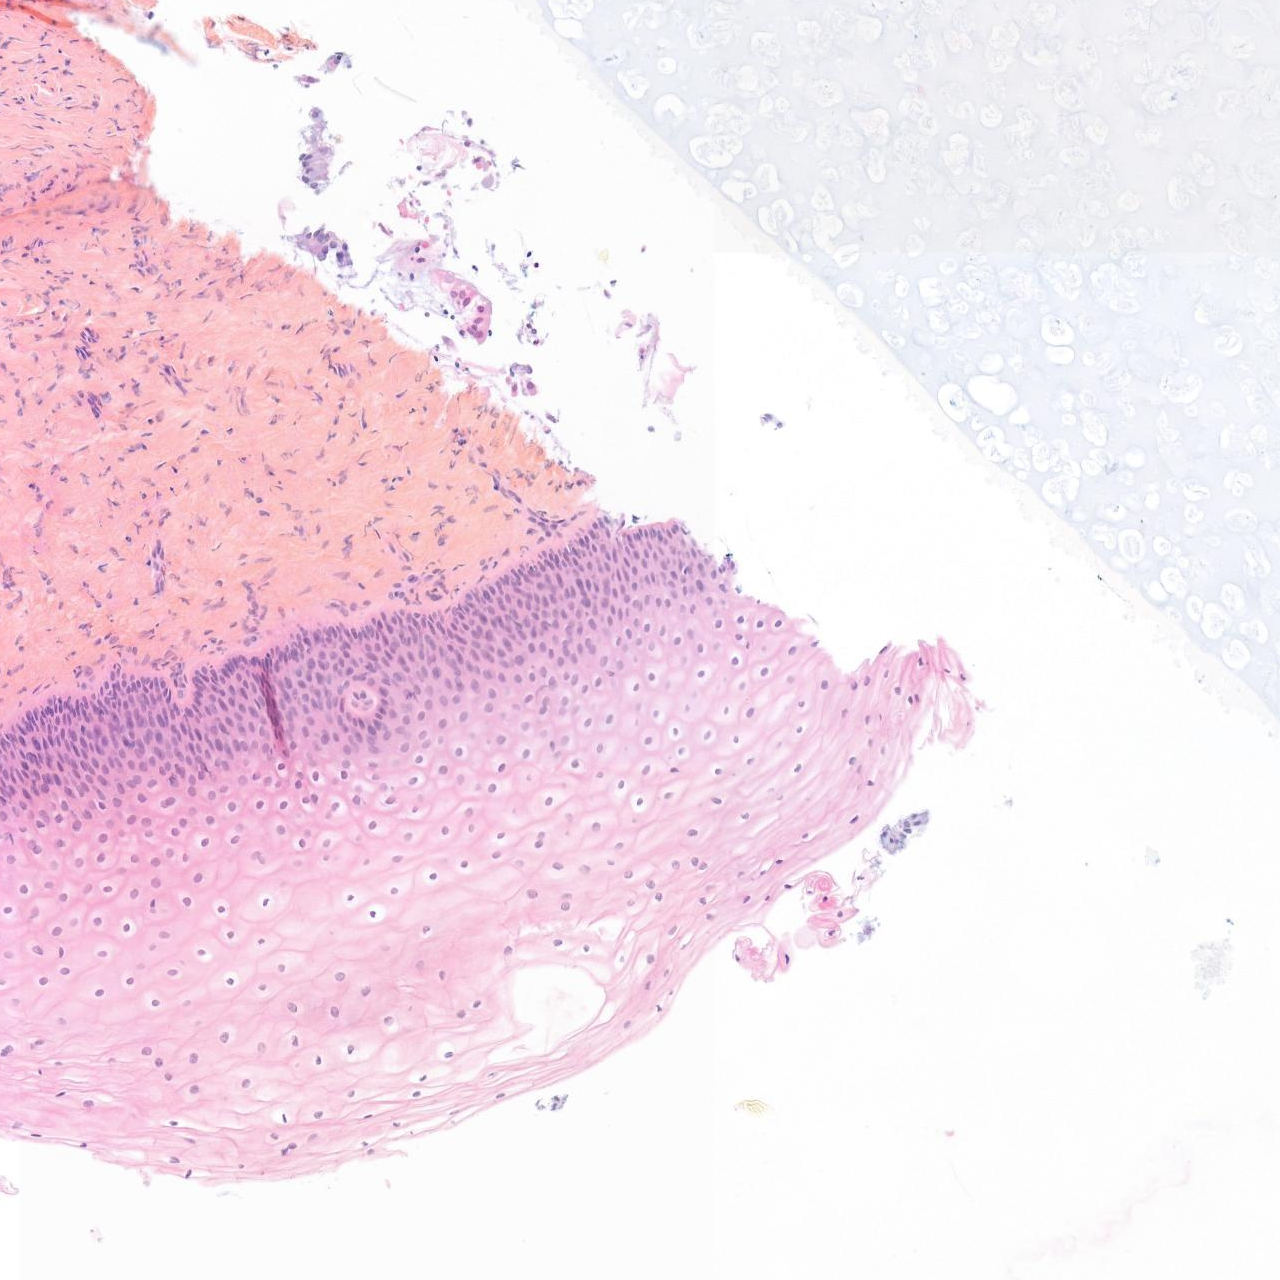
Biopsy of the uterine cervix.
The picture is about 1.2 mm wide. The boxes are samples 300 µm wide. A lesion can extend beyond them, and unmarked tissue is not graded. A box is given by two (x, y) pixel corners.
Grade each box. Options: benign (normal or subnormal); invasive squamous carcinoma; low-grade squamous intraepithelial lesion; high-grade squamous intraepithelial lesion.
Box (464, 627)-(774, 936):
Benign (normal or subnormal).
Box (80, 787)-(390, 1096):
Benign (normal or subnormal).
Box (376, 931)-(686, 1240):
Benign (normal or subnormal).
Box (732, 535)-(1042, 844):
Benign (normal or subnormal).